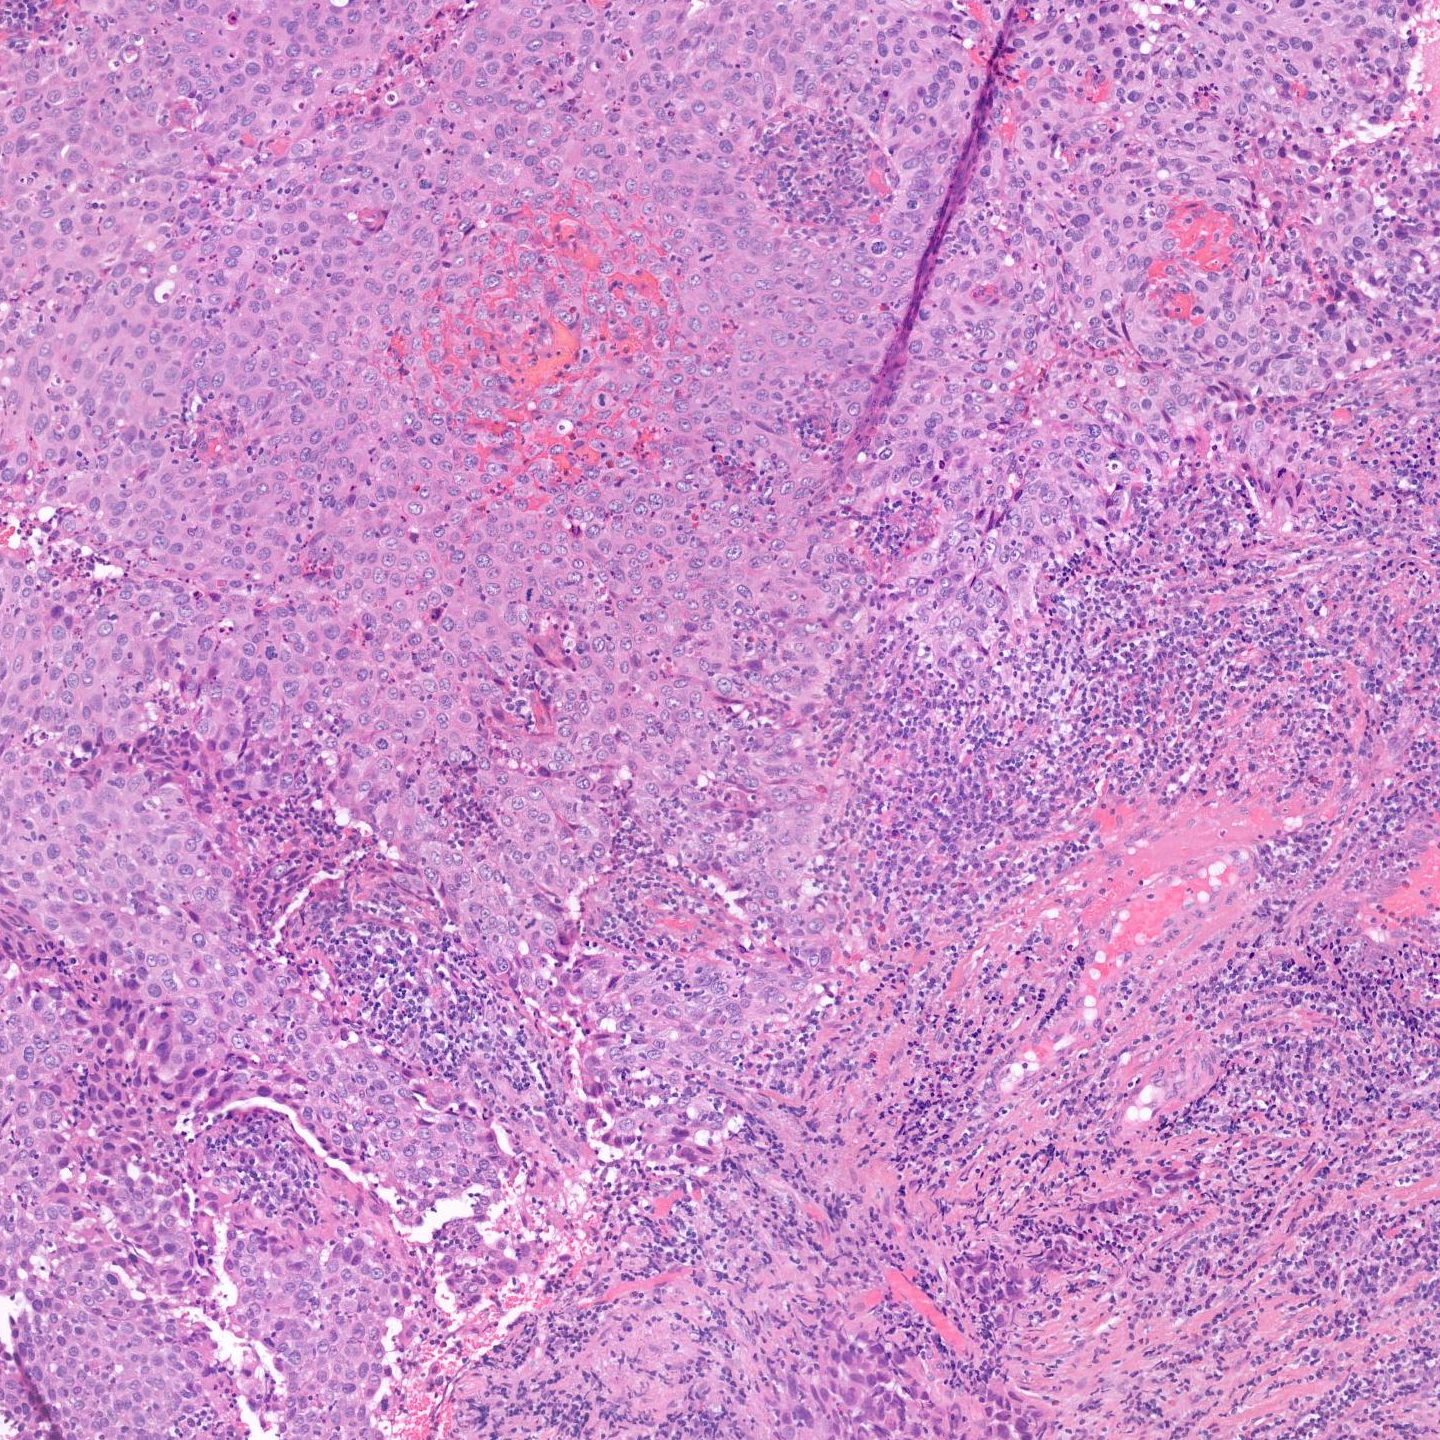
Cervical biopsy.
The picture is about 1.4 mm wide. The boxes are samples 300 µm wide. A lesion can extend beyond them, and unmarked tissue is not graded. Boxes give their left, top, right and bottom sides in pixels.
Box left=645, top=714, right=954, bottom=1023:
Invasive cancer (squamous carcinoma).